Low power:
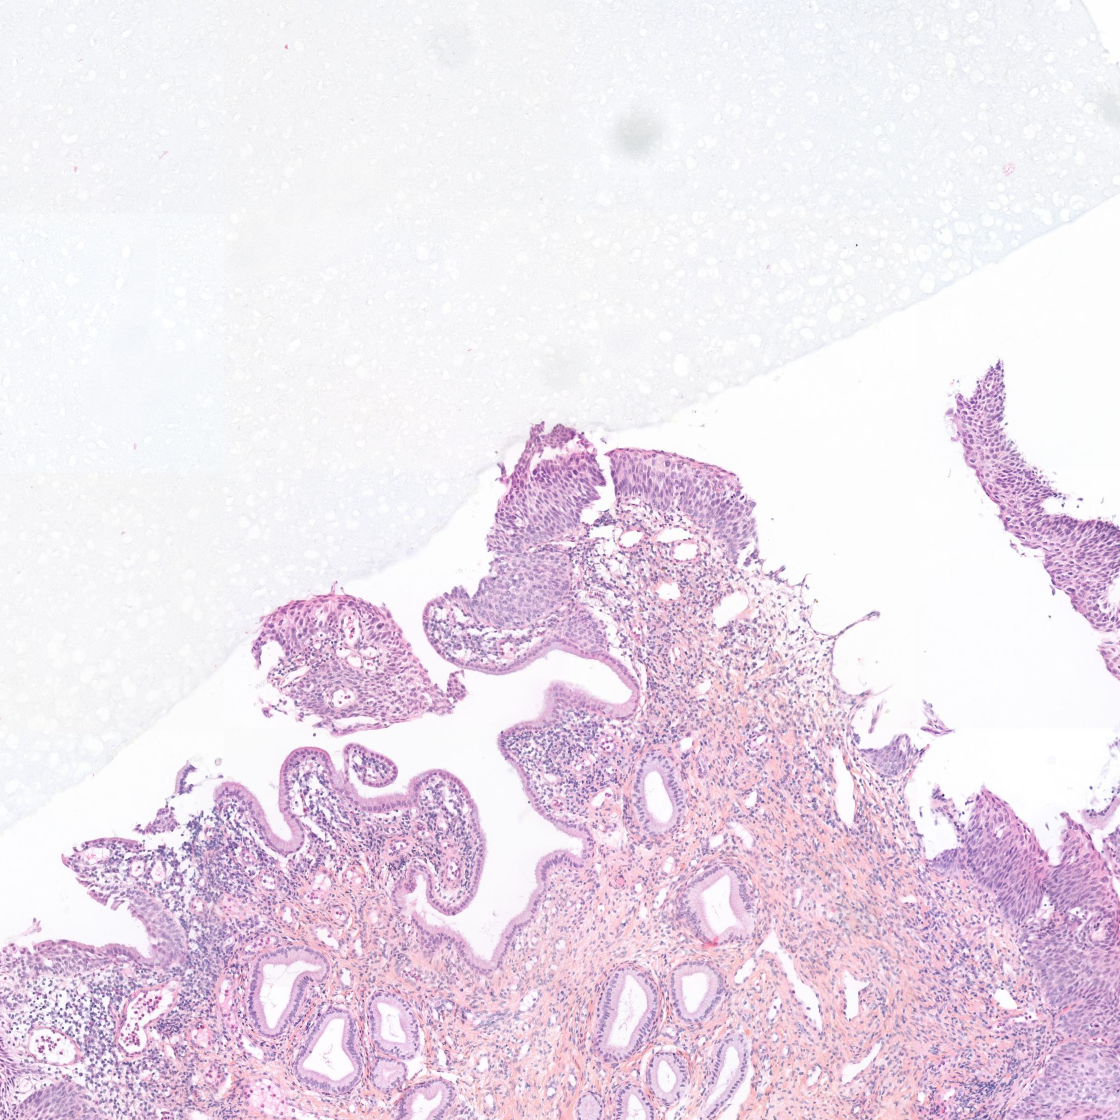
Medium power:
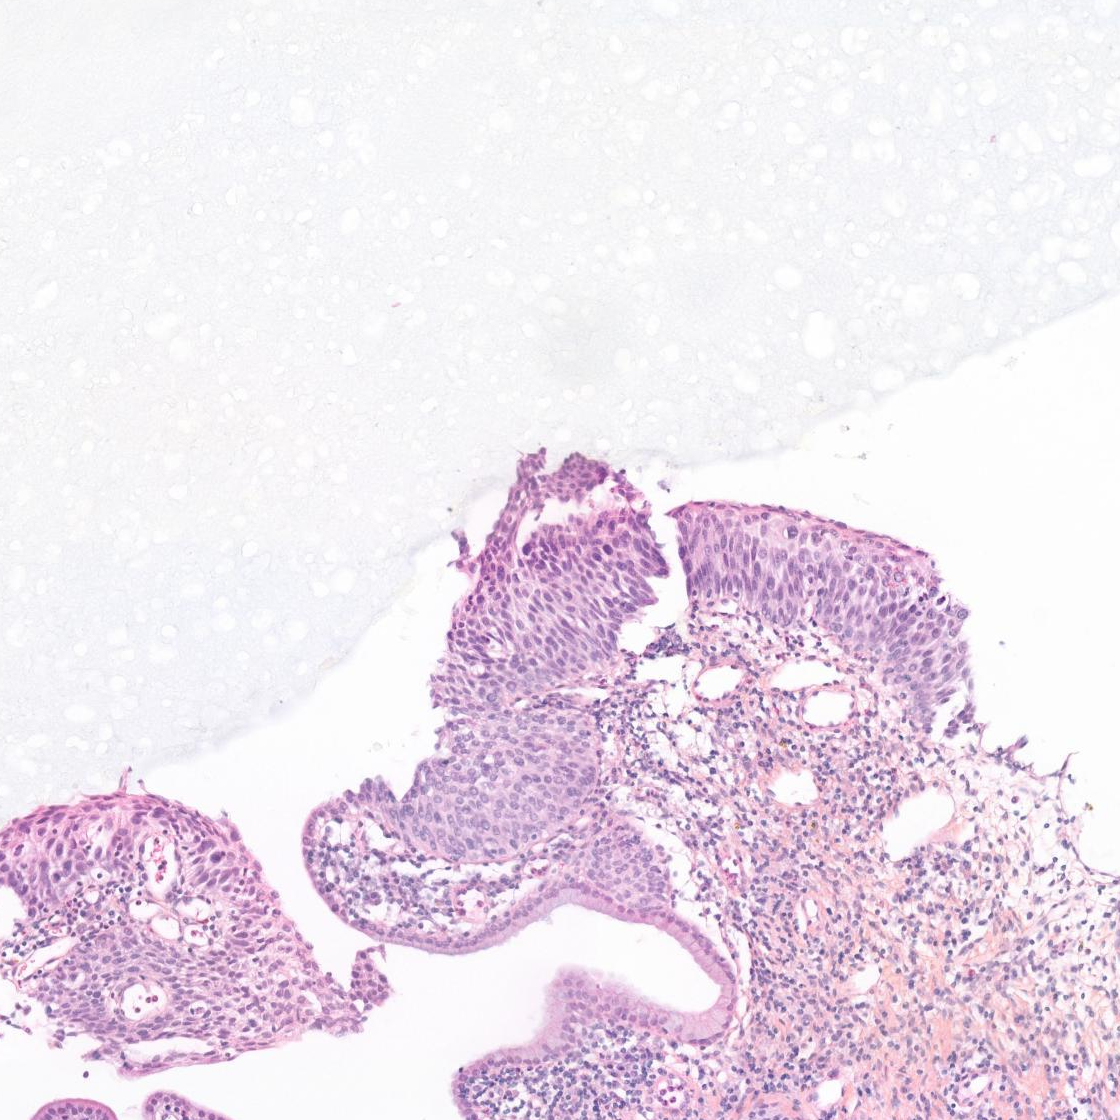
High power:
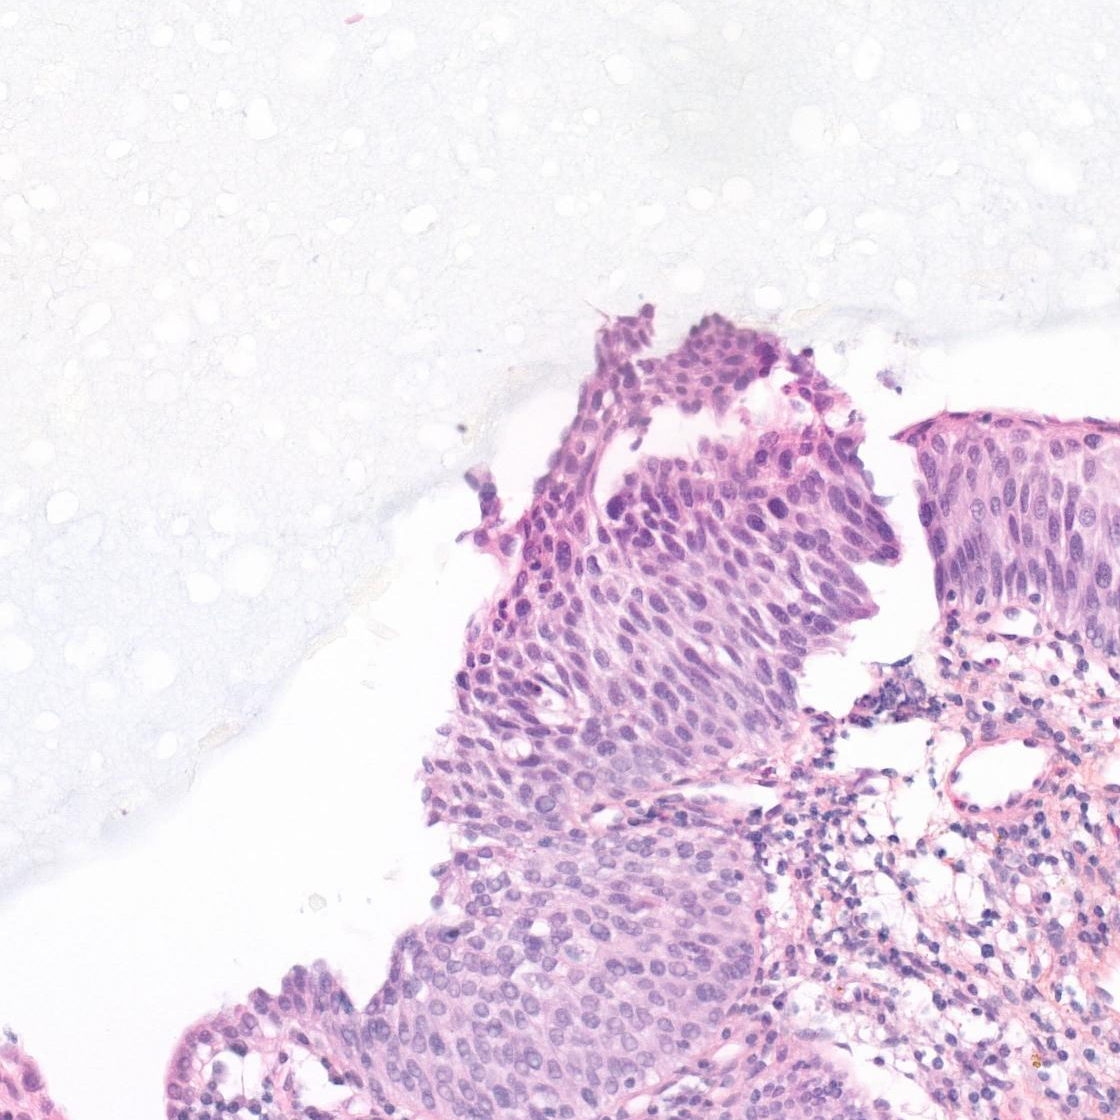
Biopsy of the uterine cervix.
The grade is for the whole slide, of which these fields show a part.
Most severe finding on the slide: high-grade squamous intraepithelial lesion.